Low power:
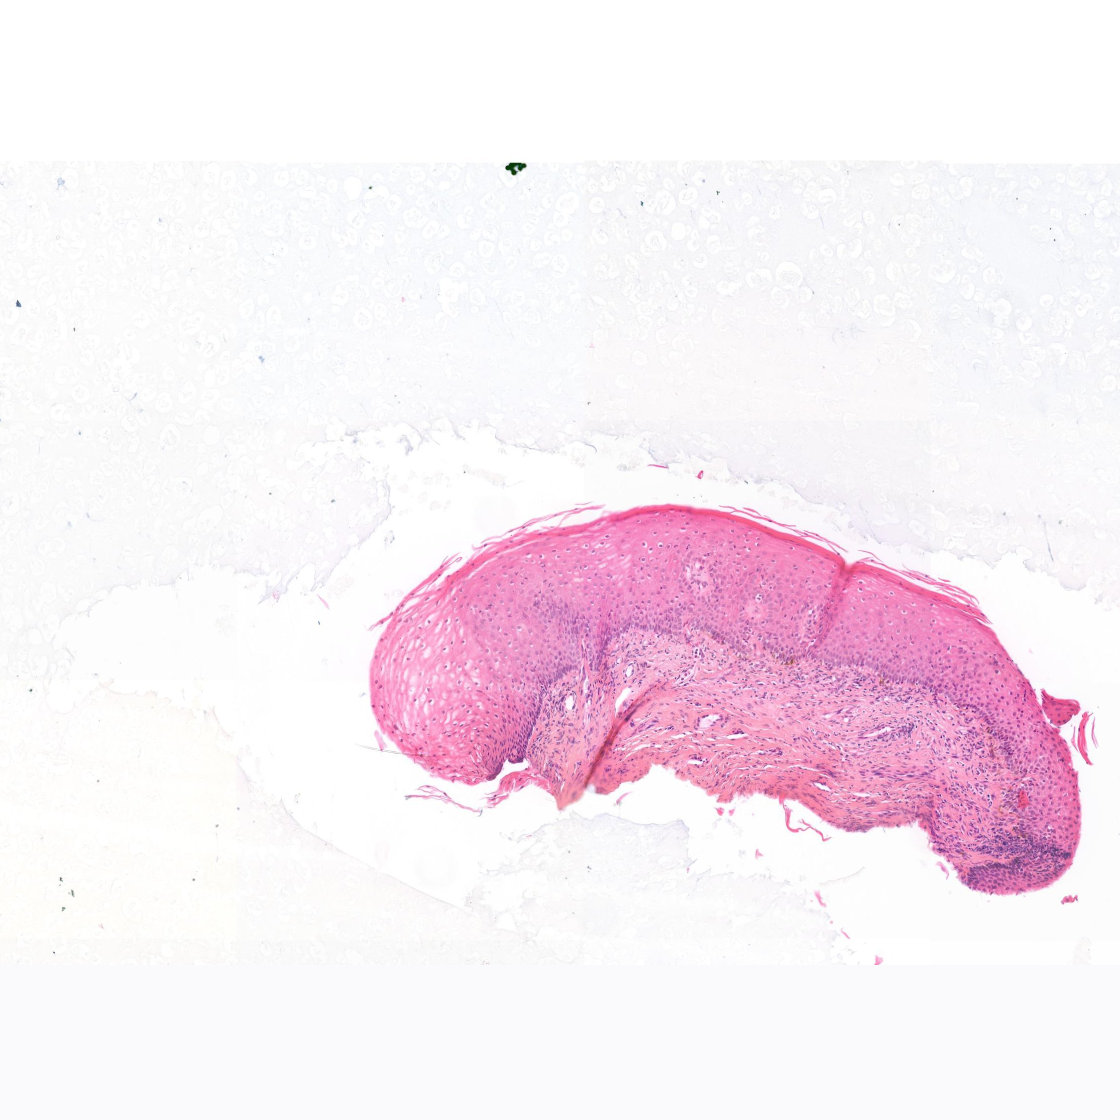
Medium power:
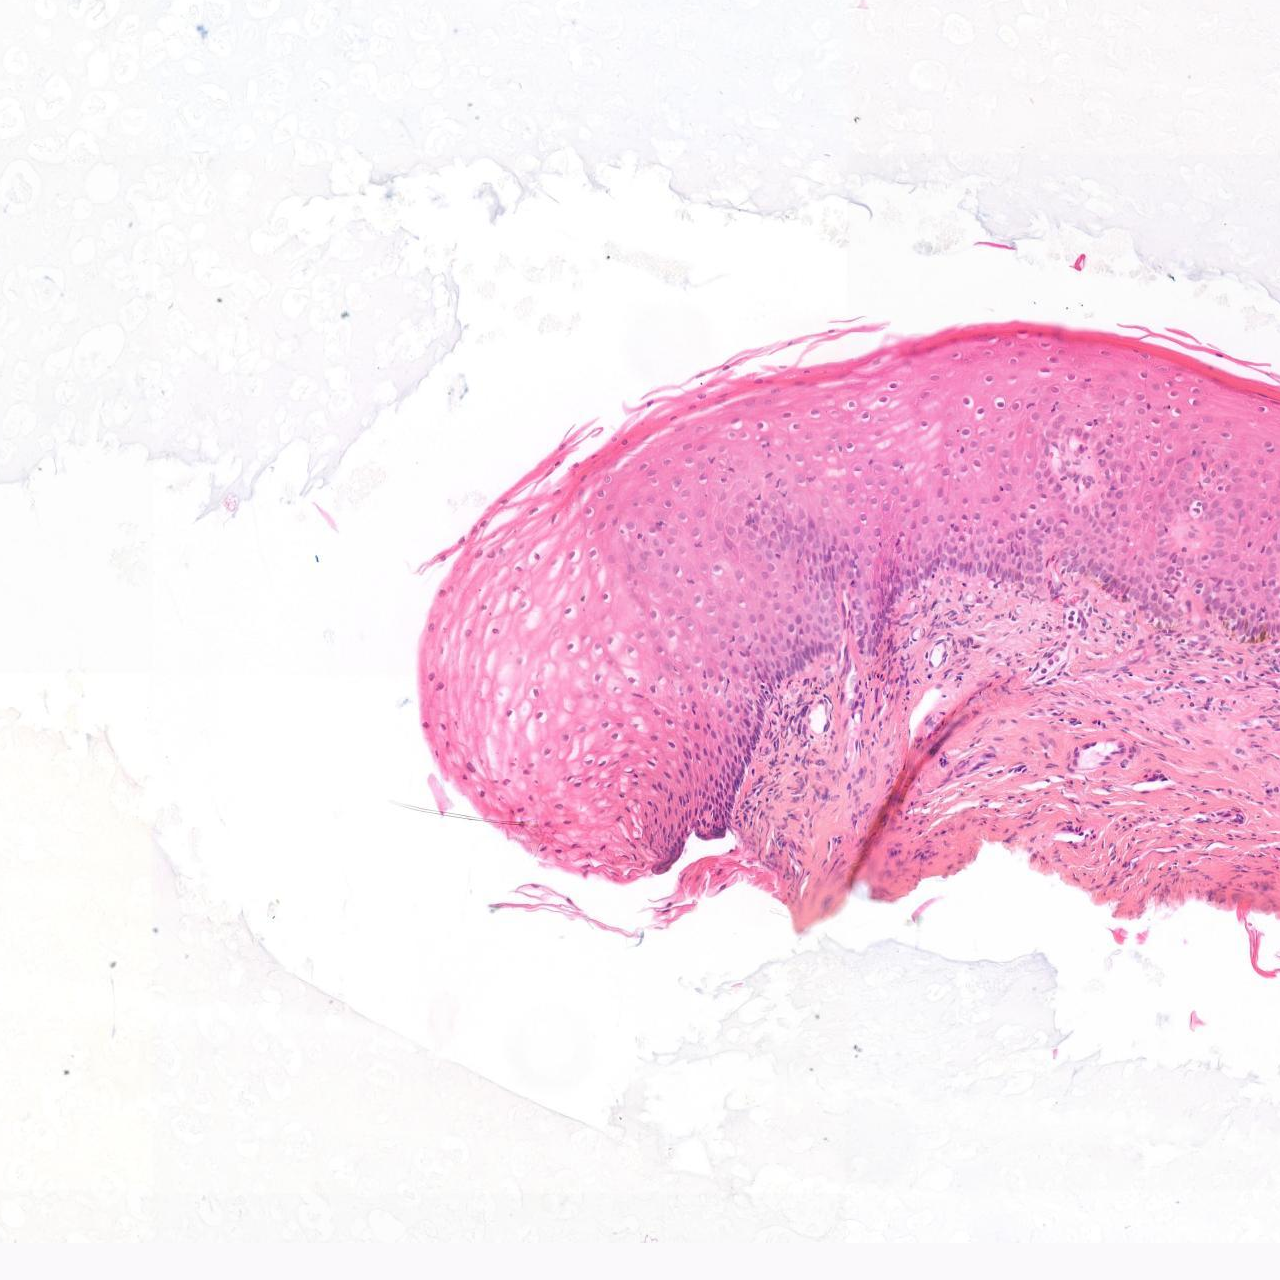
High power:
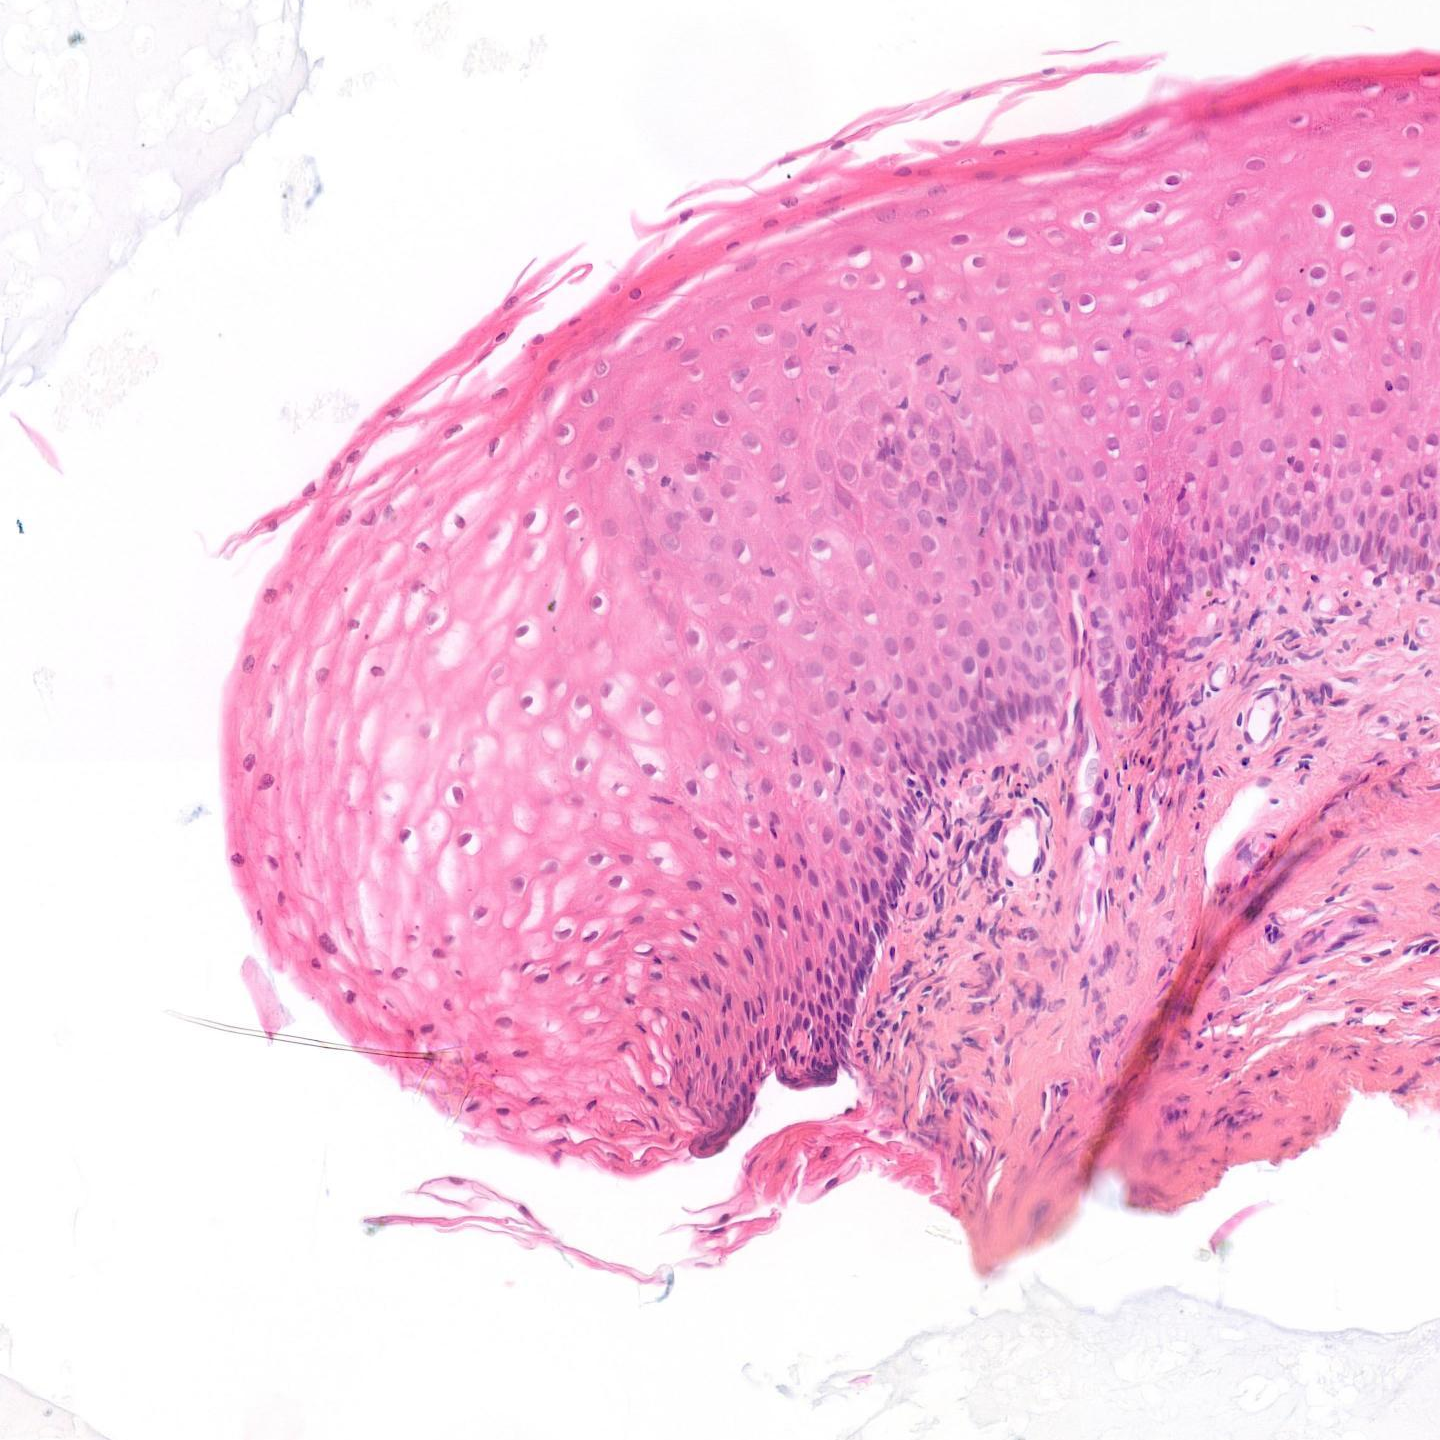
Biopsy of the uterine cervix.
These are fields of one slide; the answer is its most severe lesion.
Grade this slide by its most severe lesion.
Most severe finding on the slide: benign (normal or subnormal).